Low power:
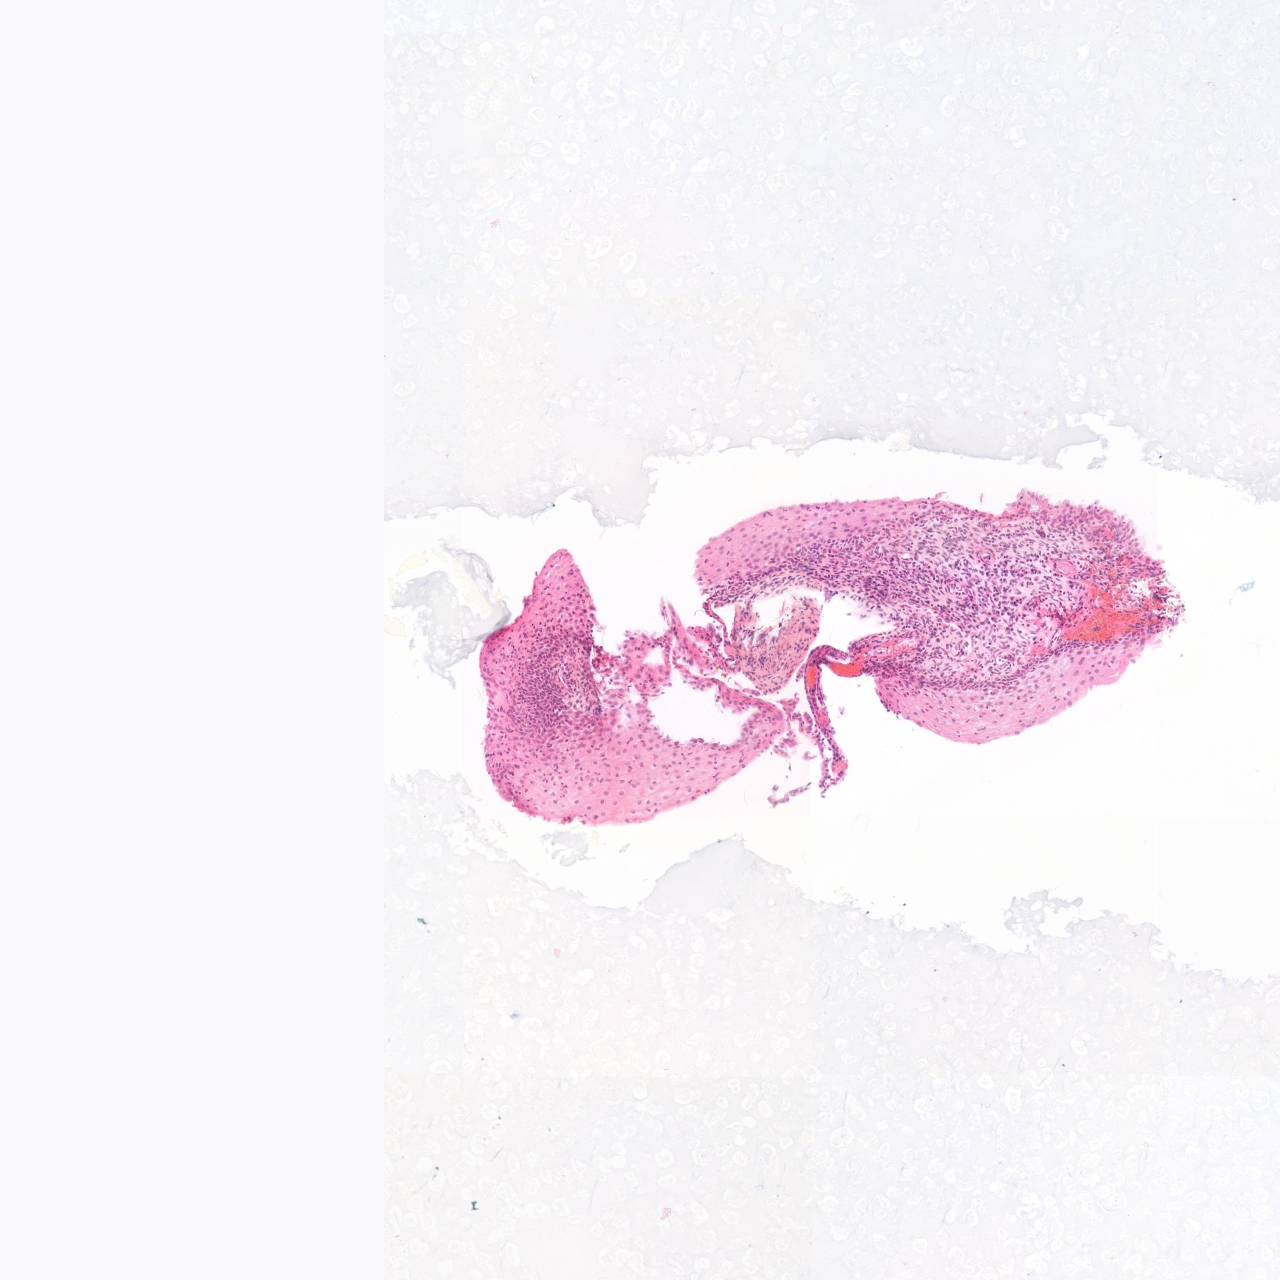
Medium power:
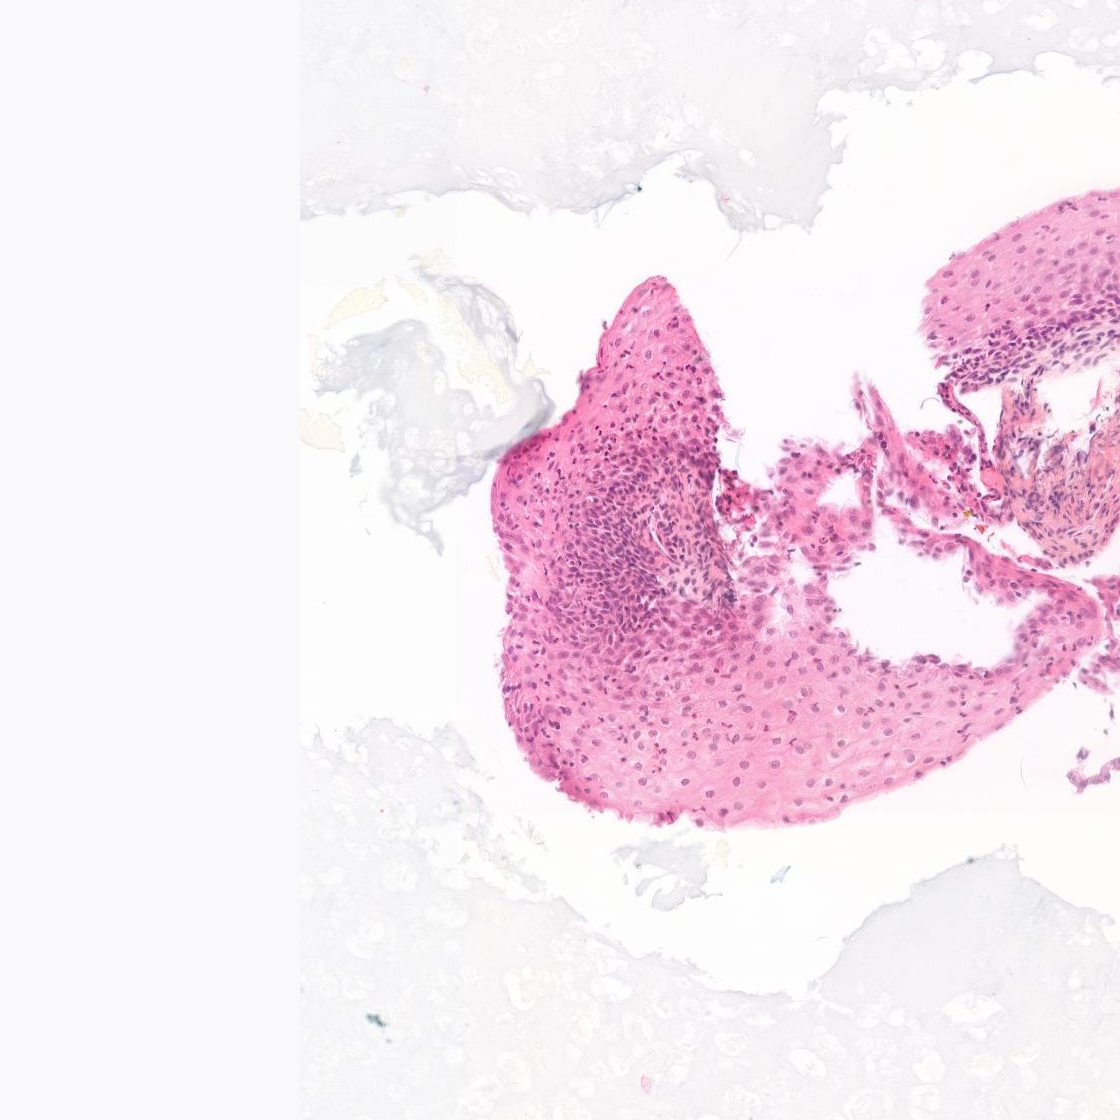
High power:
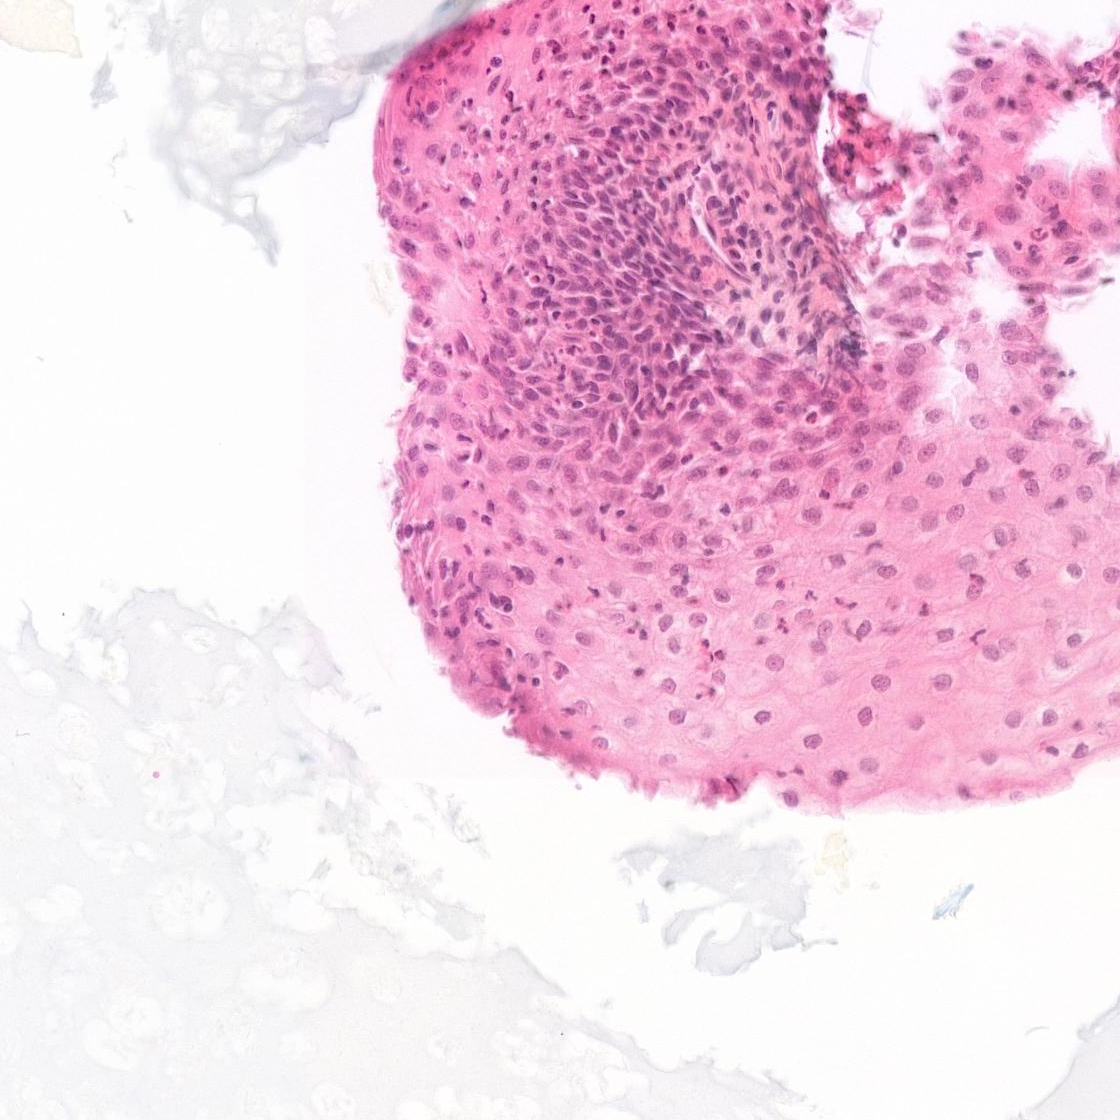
Cervical biopsy.
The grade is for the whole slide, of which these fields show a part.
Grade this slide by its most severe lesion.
Slide grade: benign.